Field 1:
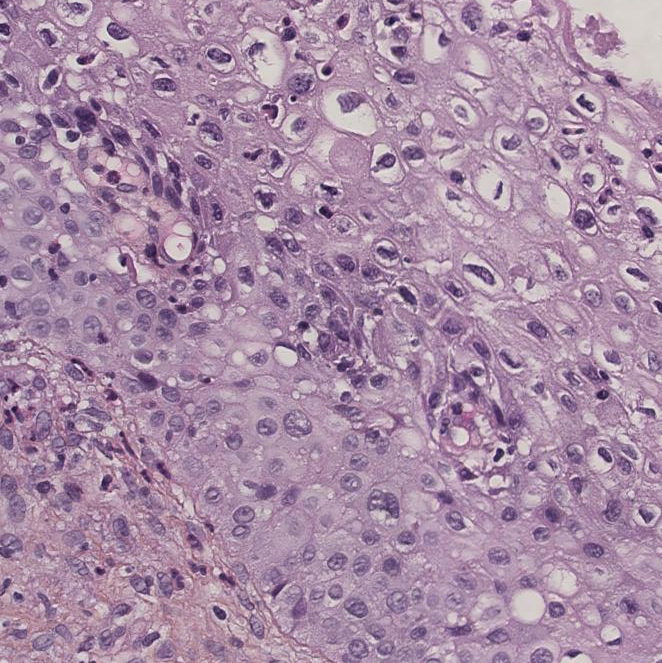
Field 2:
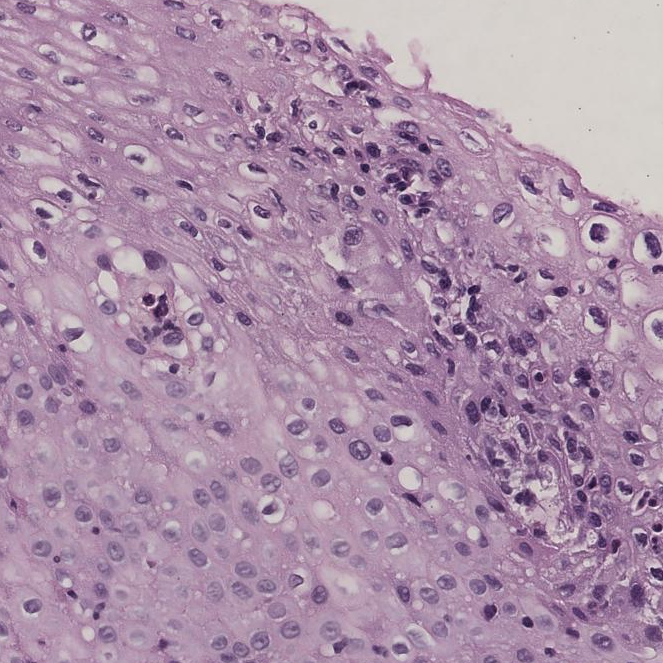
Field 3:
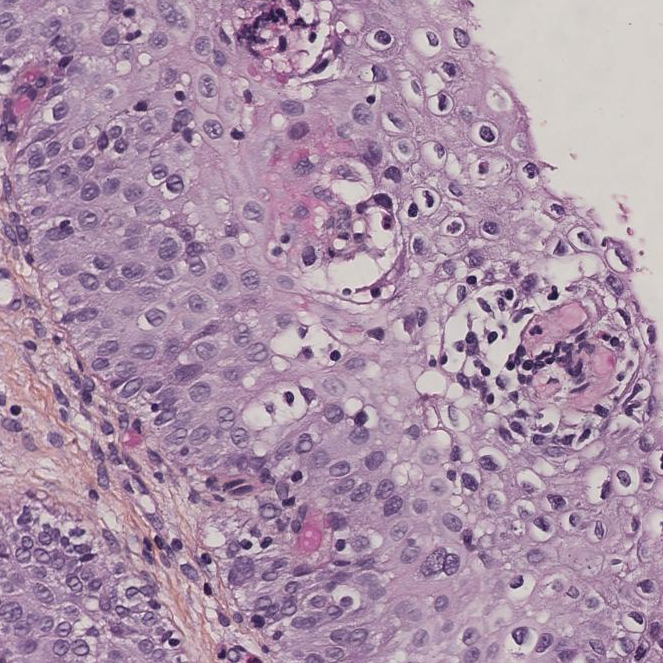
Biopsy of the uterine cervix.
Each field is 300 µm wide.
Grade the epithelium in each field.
Field 1: low-grade squamous intraepithelial lesion.
Field 2: low-grade squamous intraepithelial lesion.
Field 3: low-grade squamous intraepithelial lesion.